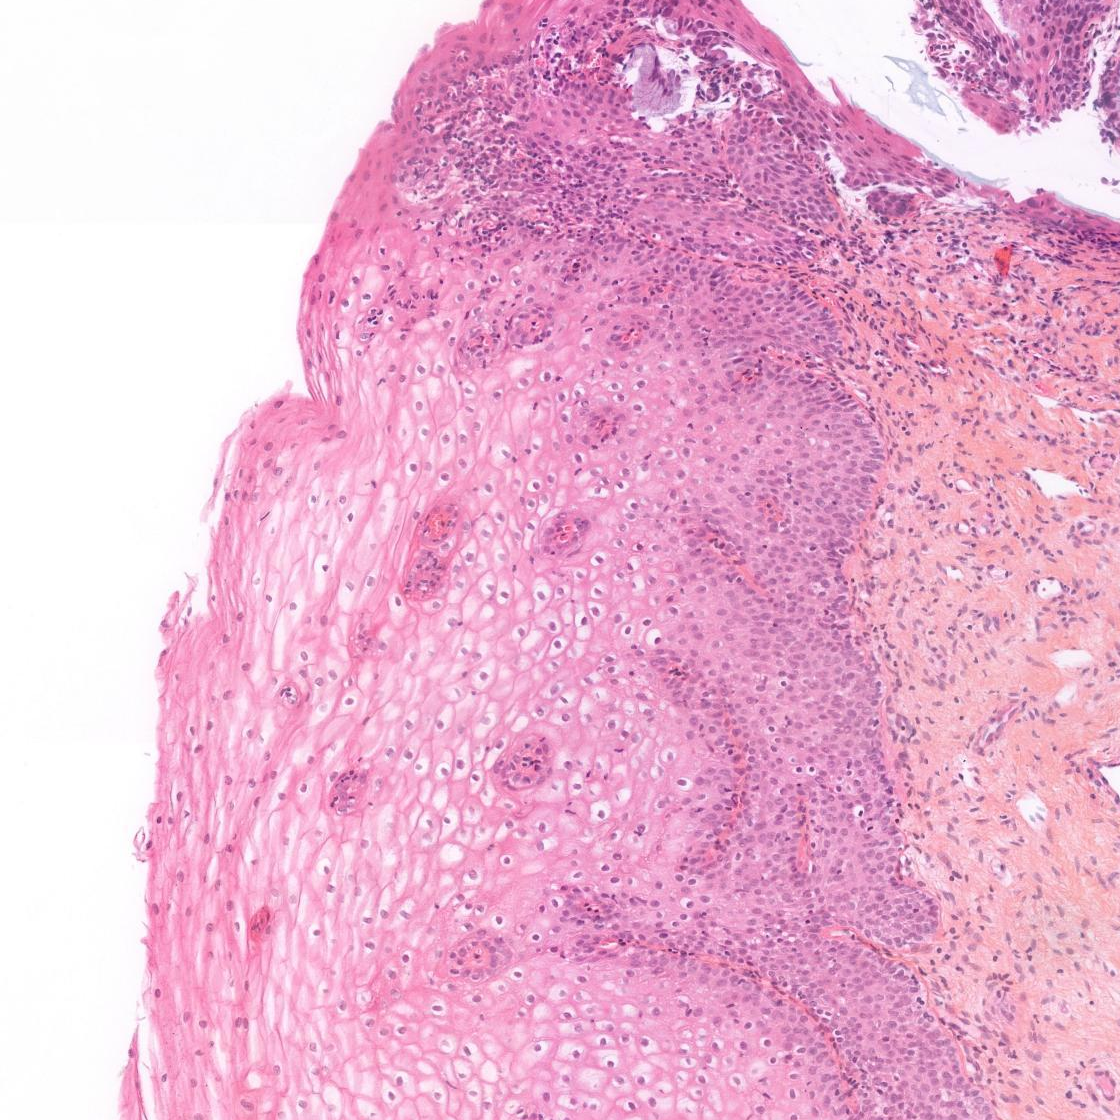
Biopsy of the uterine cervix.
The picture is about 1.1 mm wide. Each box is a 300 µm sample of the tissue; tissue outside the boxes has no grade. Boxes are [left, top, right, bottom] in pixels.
Benign (normal or subnormal): [655, 174, 964, 483]; [637, 558, 946, 867]